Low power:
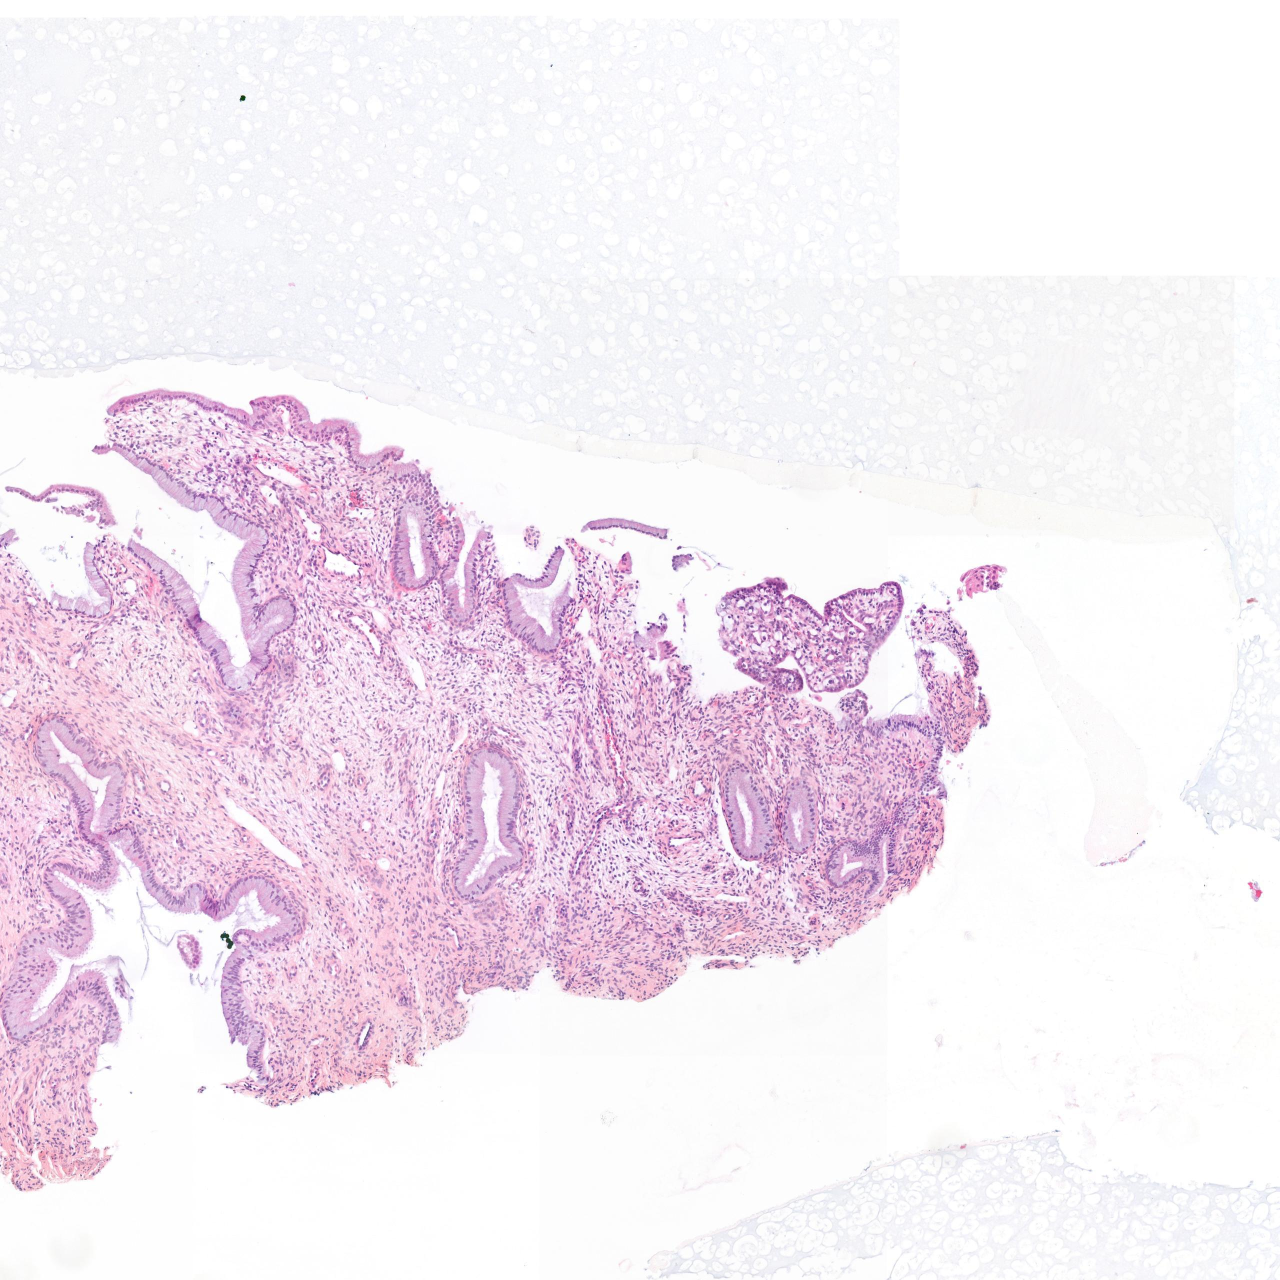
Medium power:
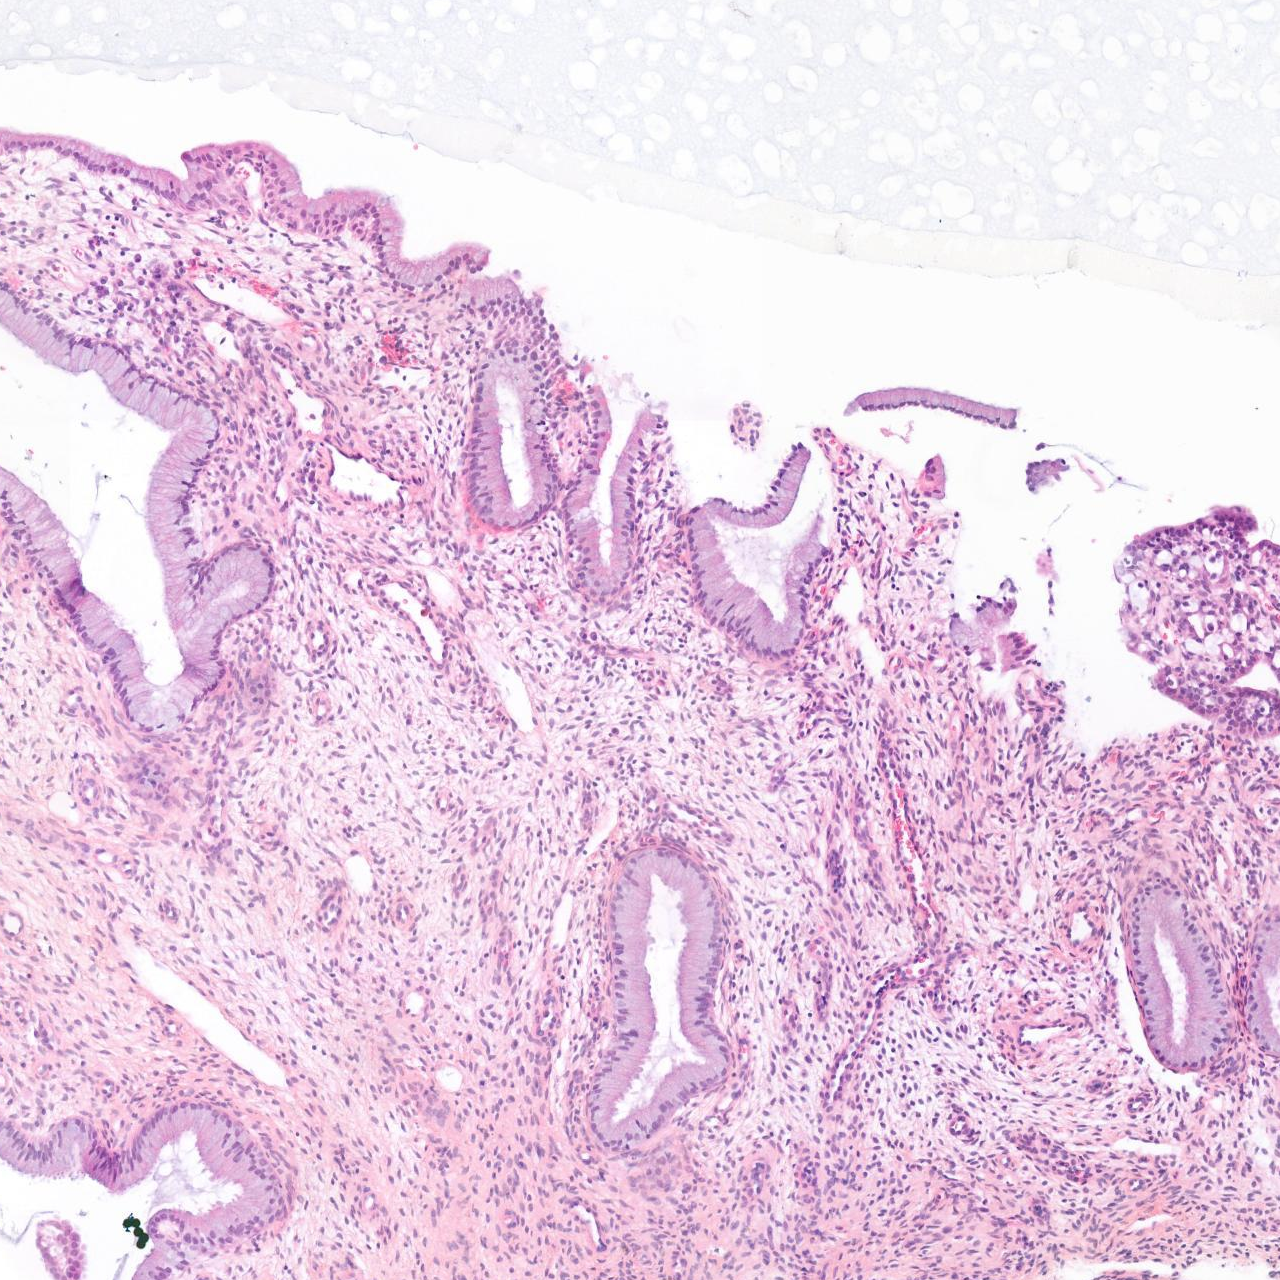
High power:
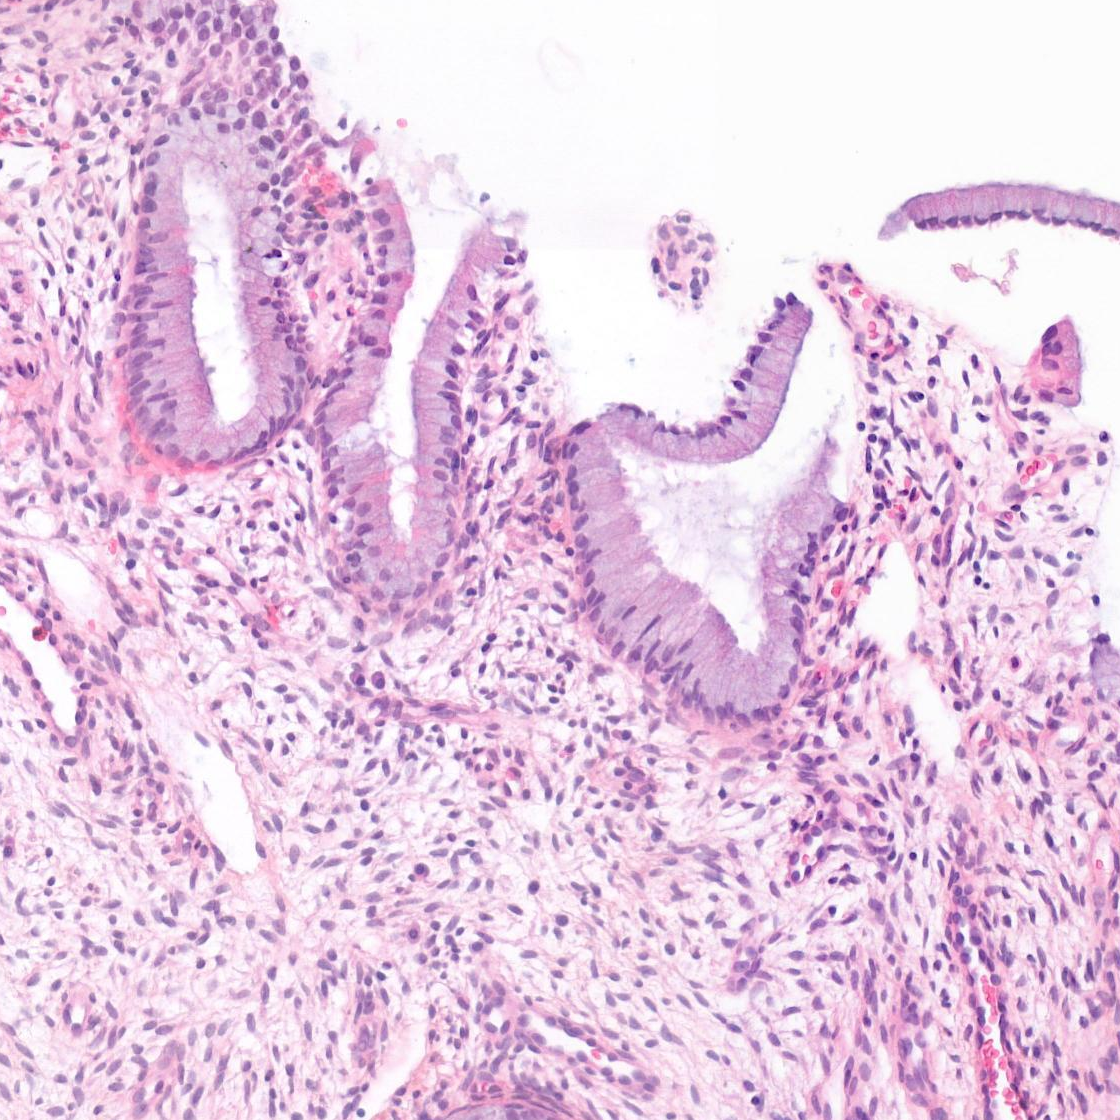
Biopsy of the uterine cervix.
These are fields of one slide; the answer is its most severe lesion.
Most severe finding on the slide: benign.